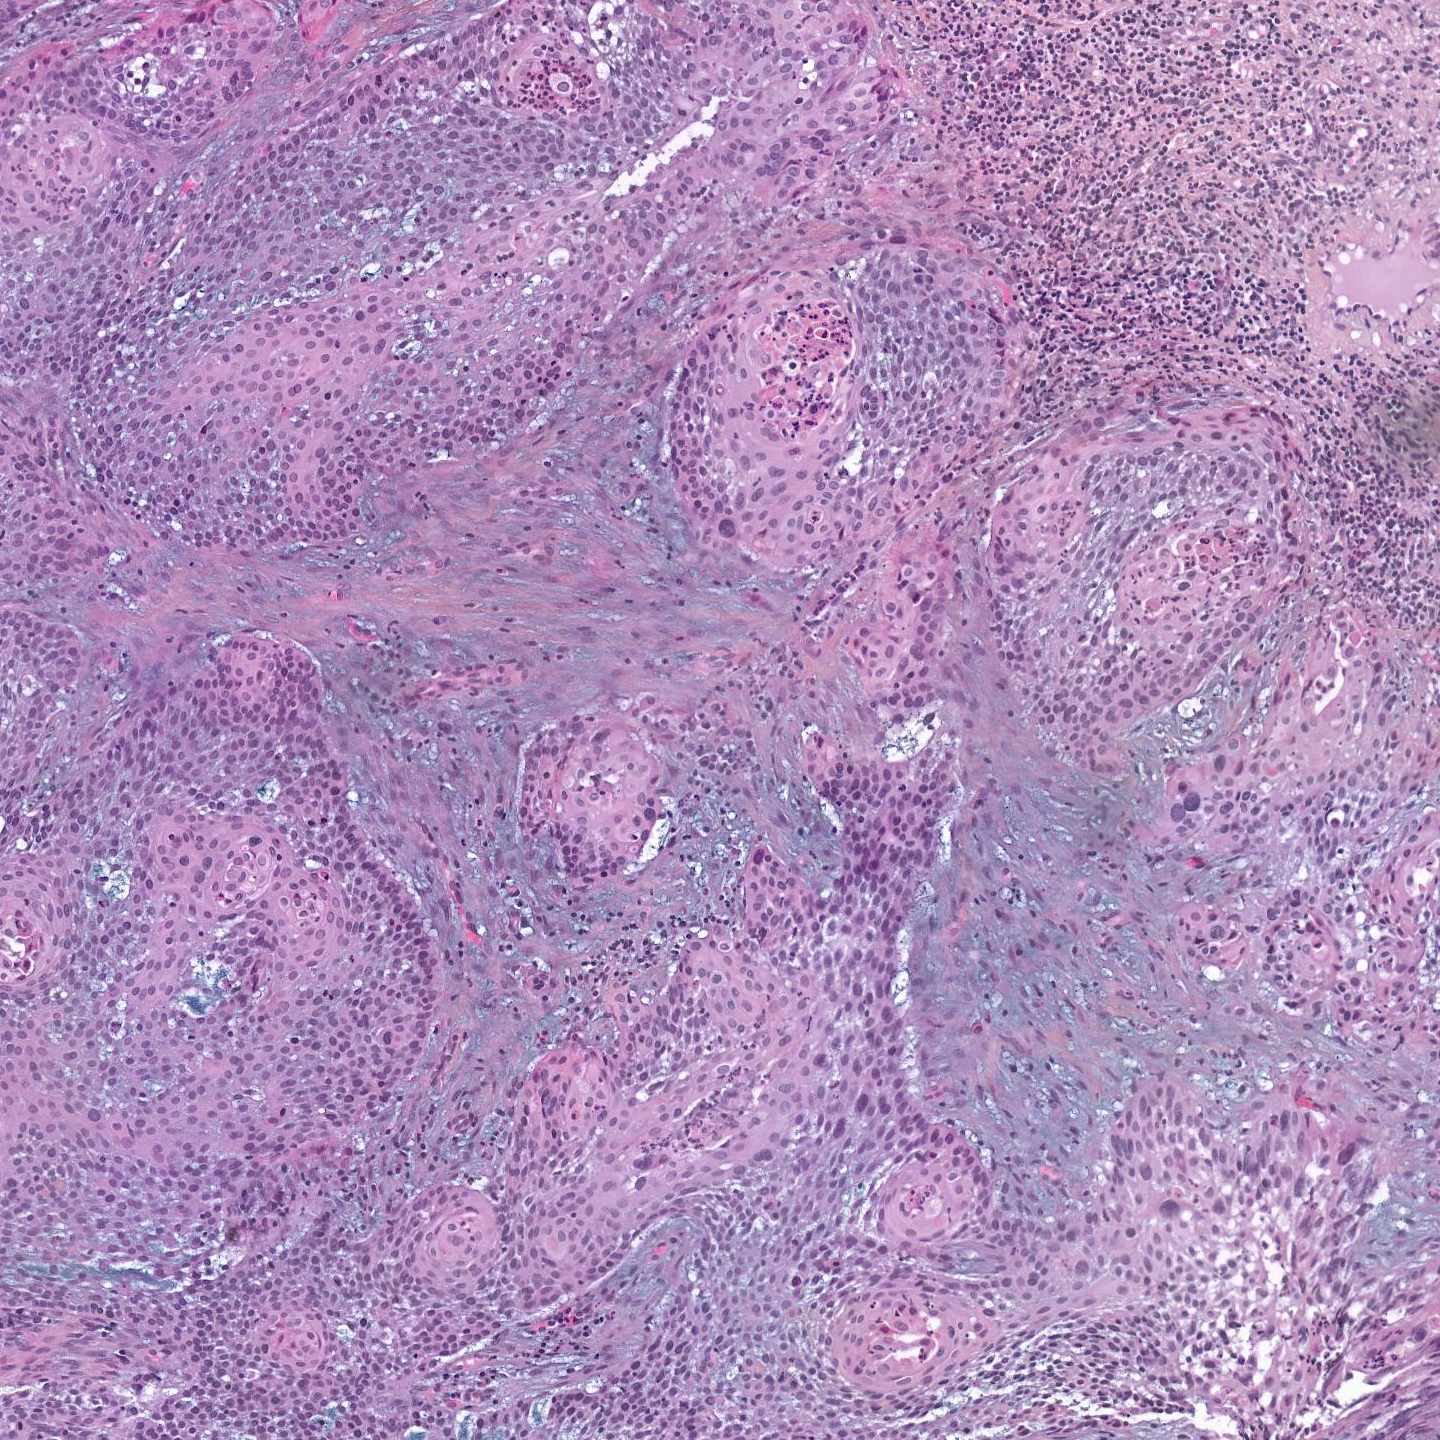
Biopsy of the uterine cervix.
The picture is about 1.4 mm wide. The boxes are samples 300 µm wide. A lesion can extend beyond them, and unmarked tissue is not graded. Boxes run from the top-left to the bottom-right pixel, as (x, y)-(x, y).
Invasive cancer (squamous carcinoma): (1038, 676)-(1347, 985)